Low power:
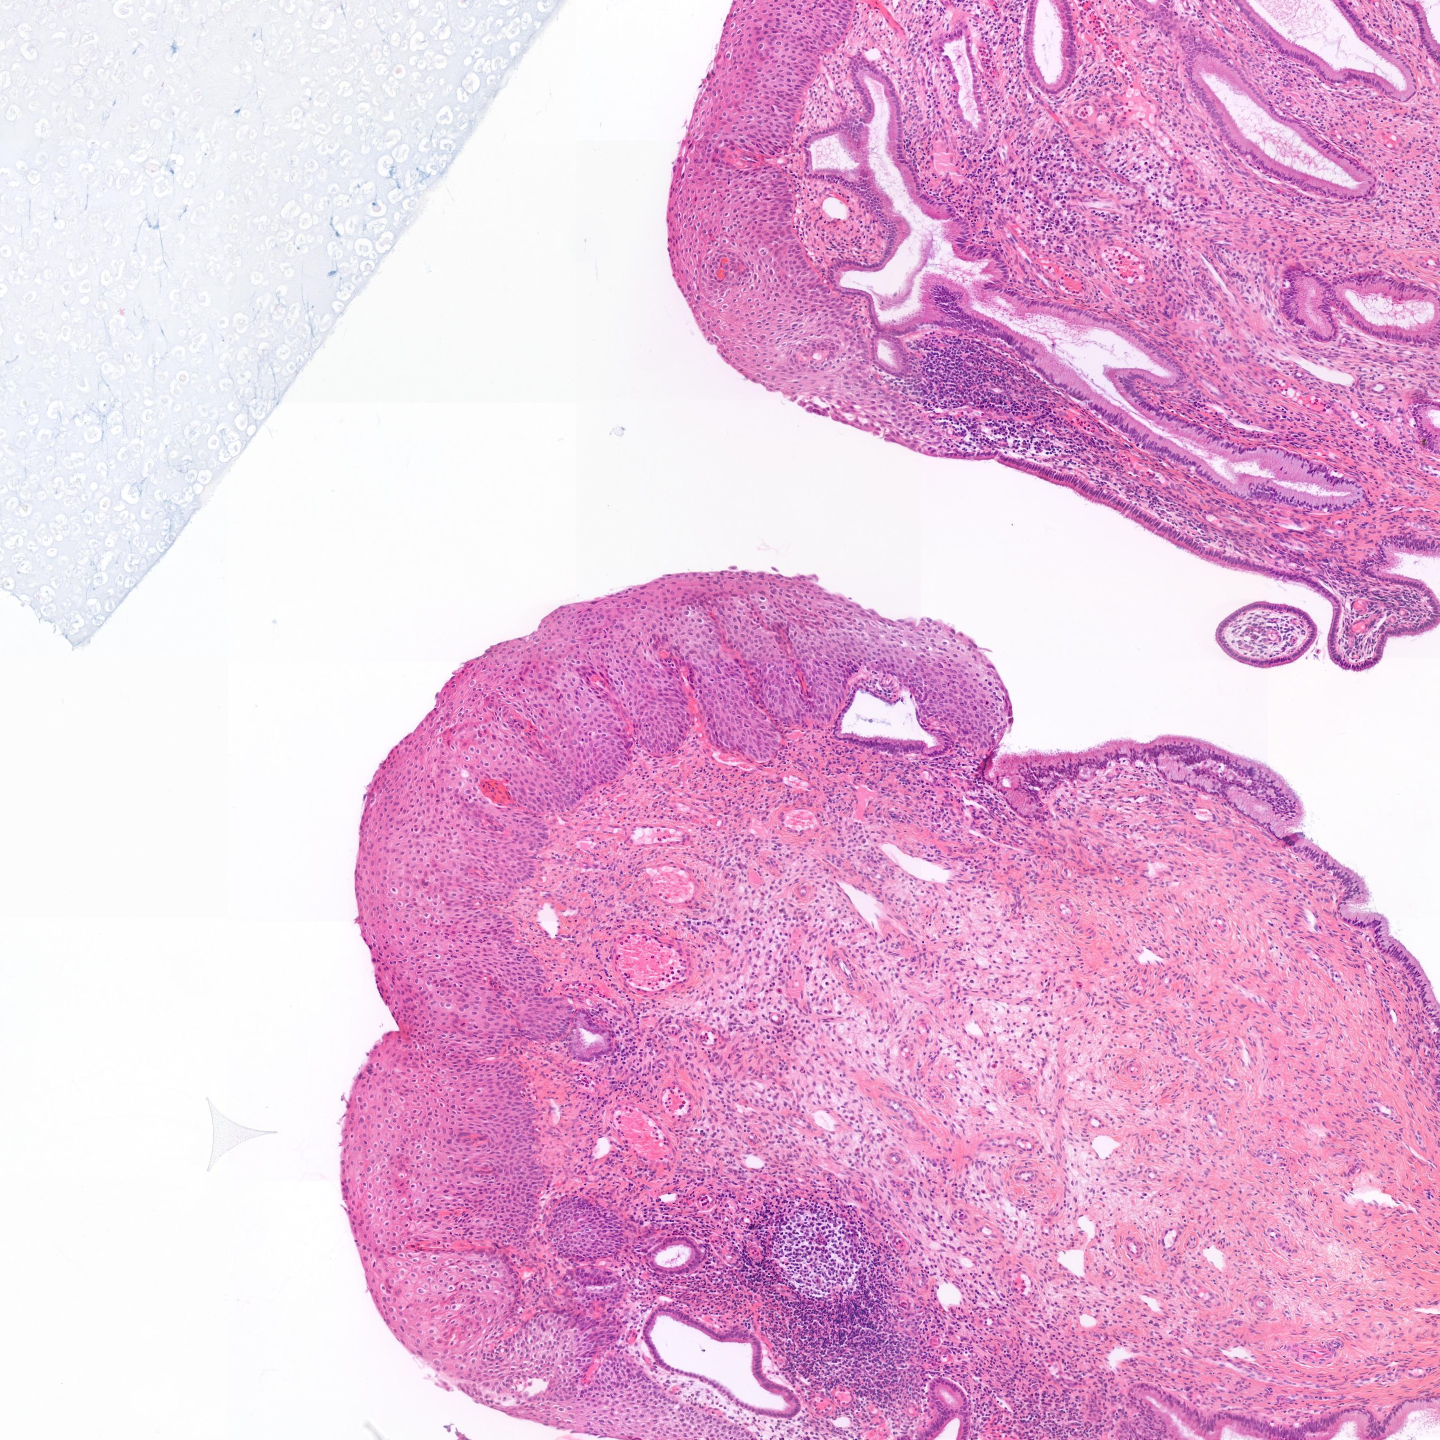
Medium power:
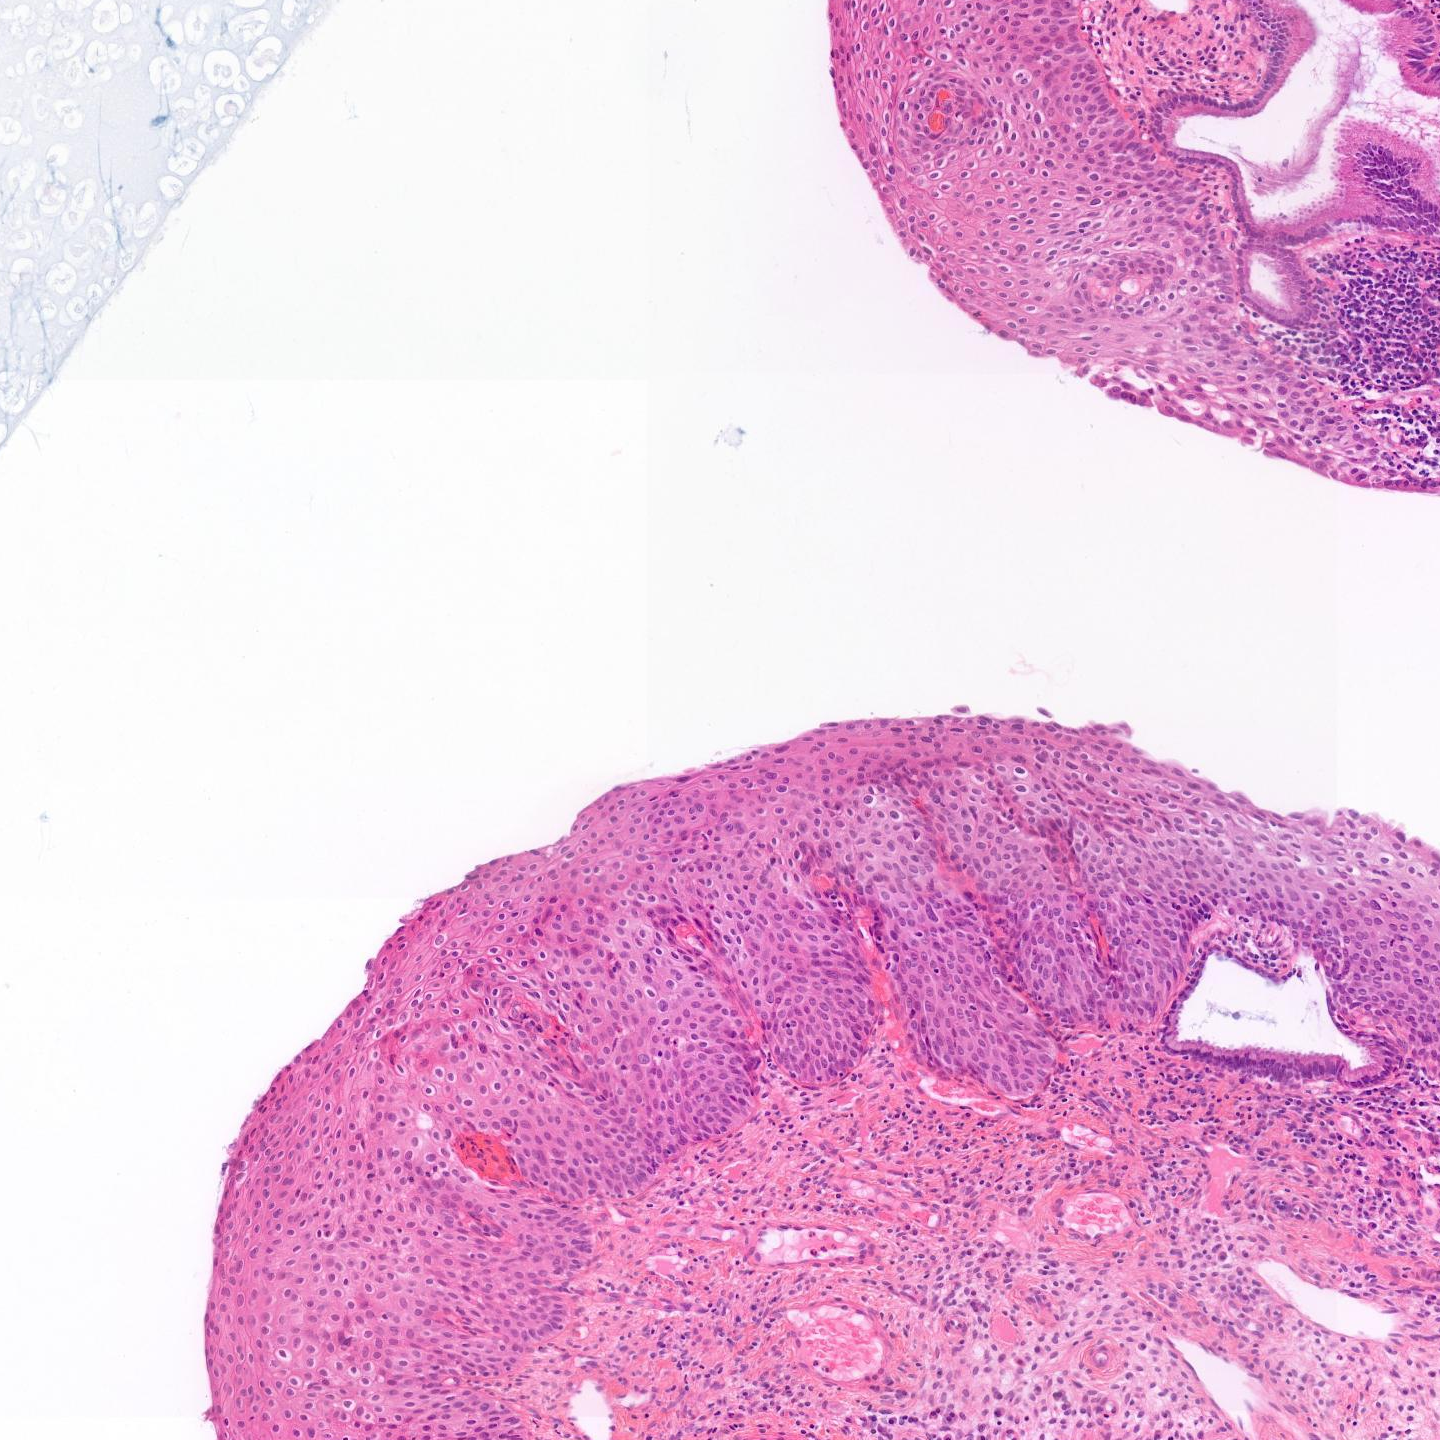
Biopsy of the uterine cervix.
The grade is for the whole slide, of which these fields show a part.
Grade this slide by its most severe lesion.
Most severe finding on the slide: LSIL (low-grade squamous intraepithelial lesion).